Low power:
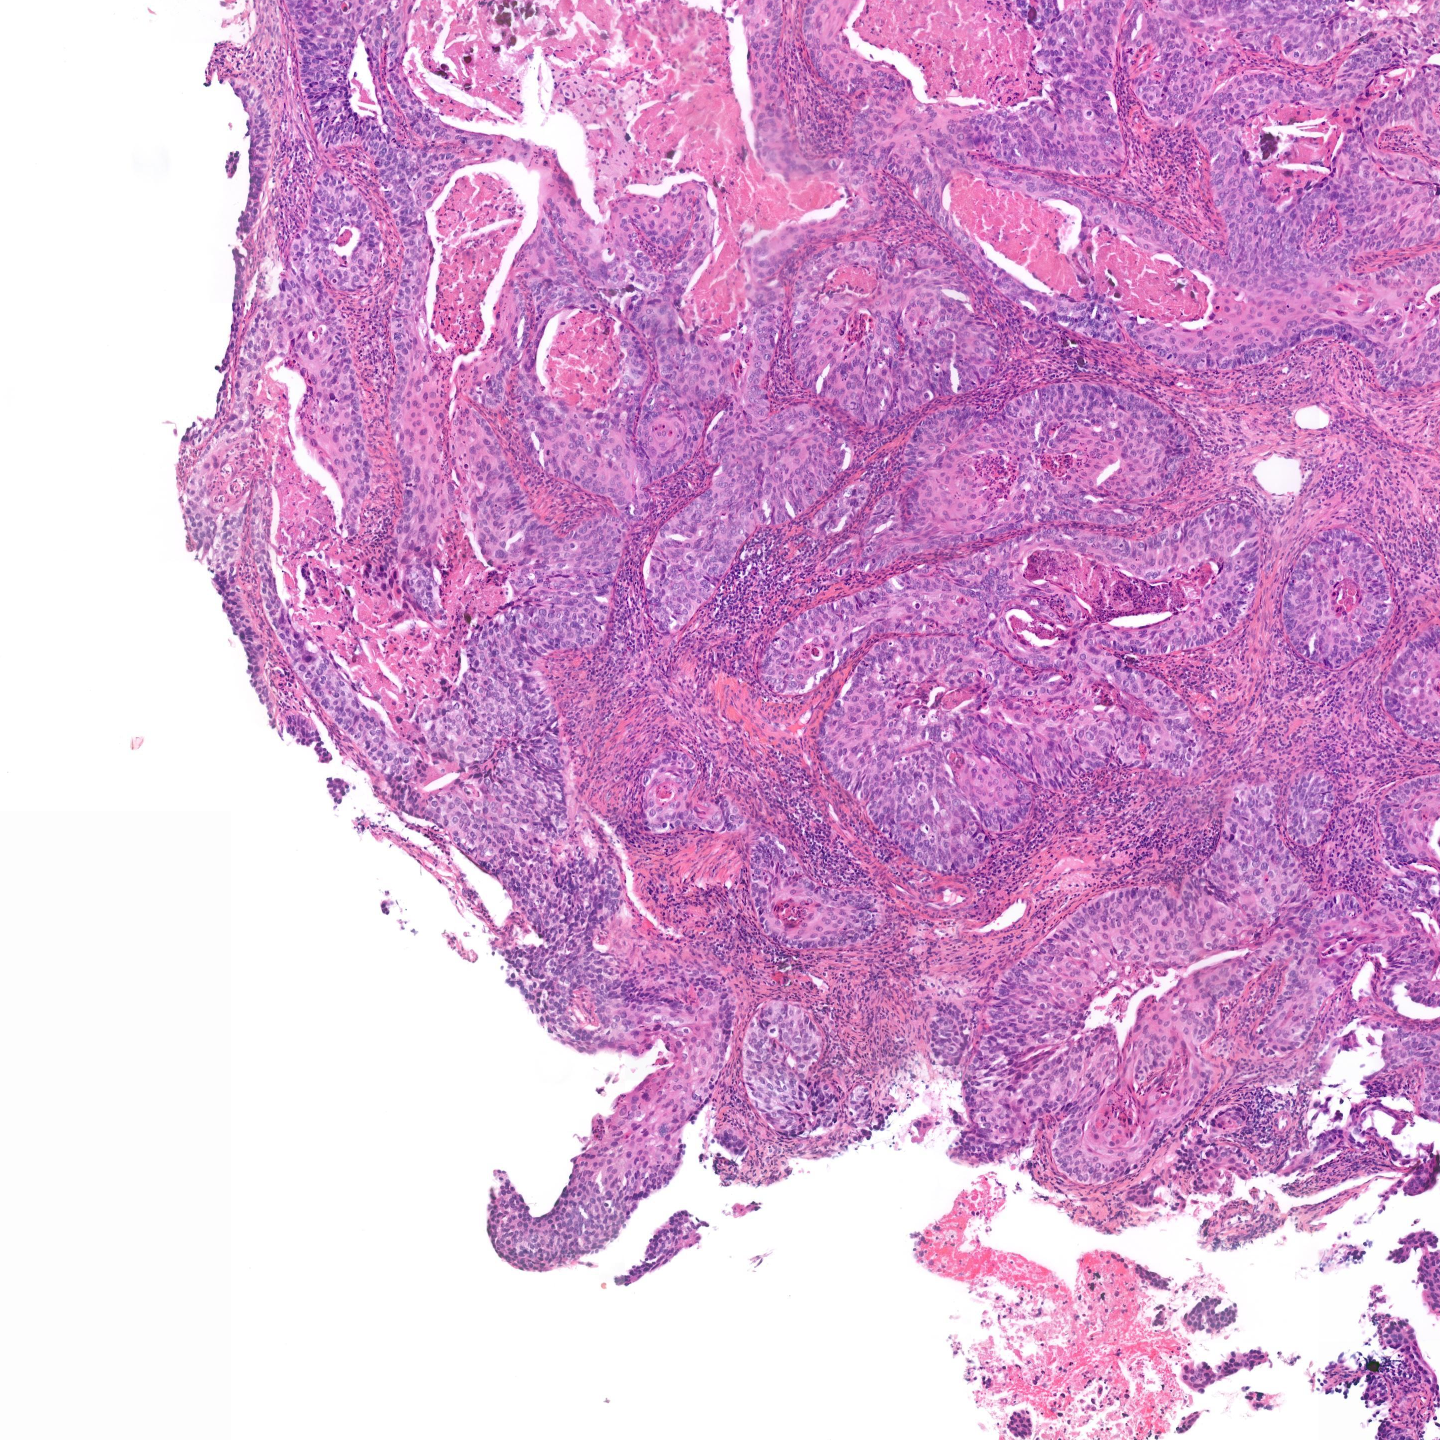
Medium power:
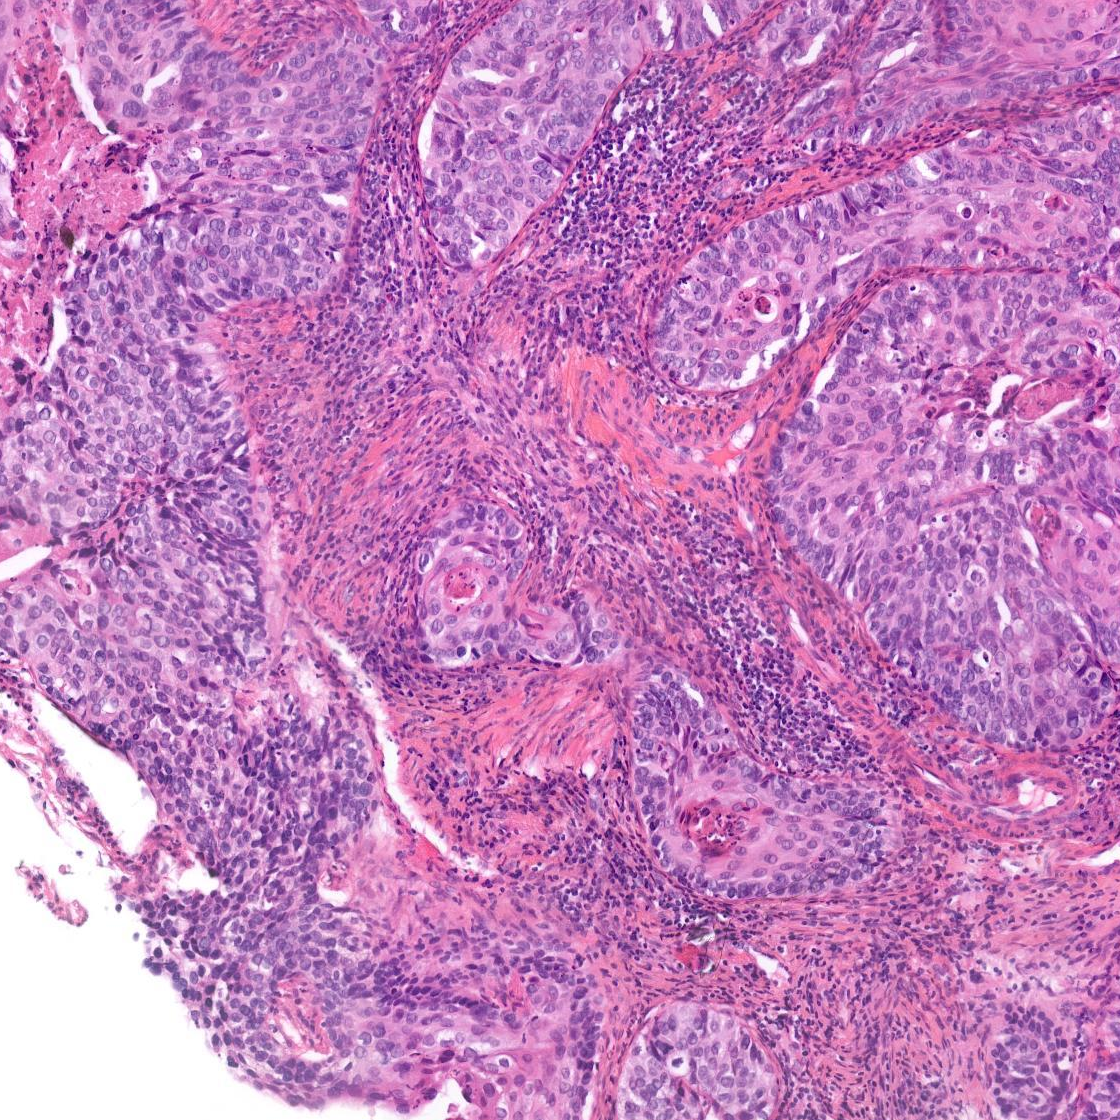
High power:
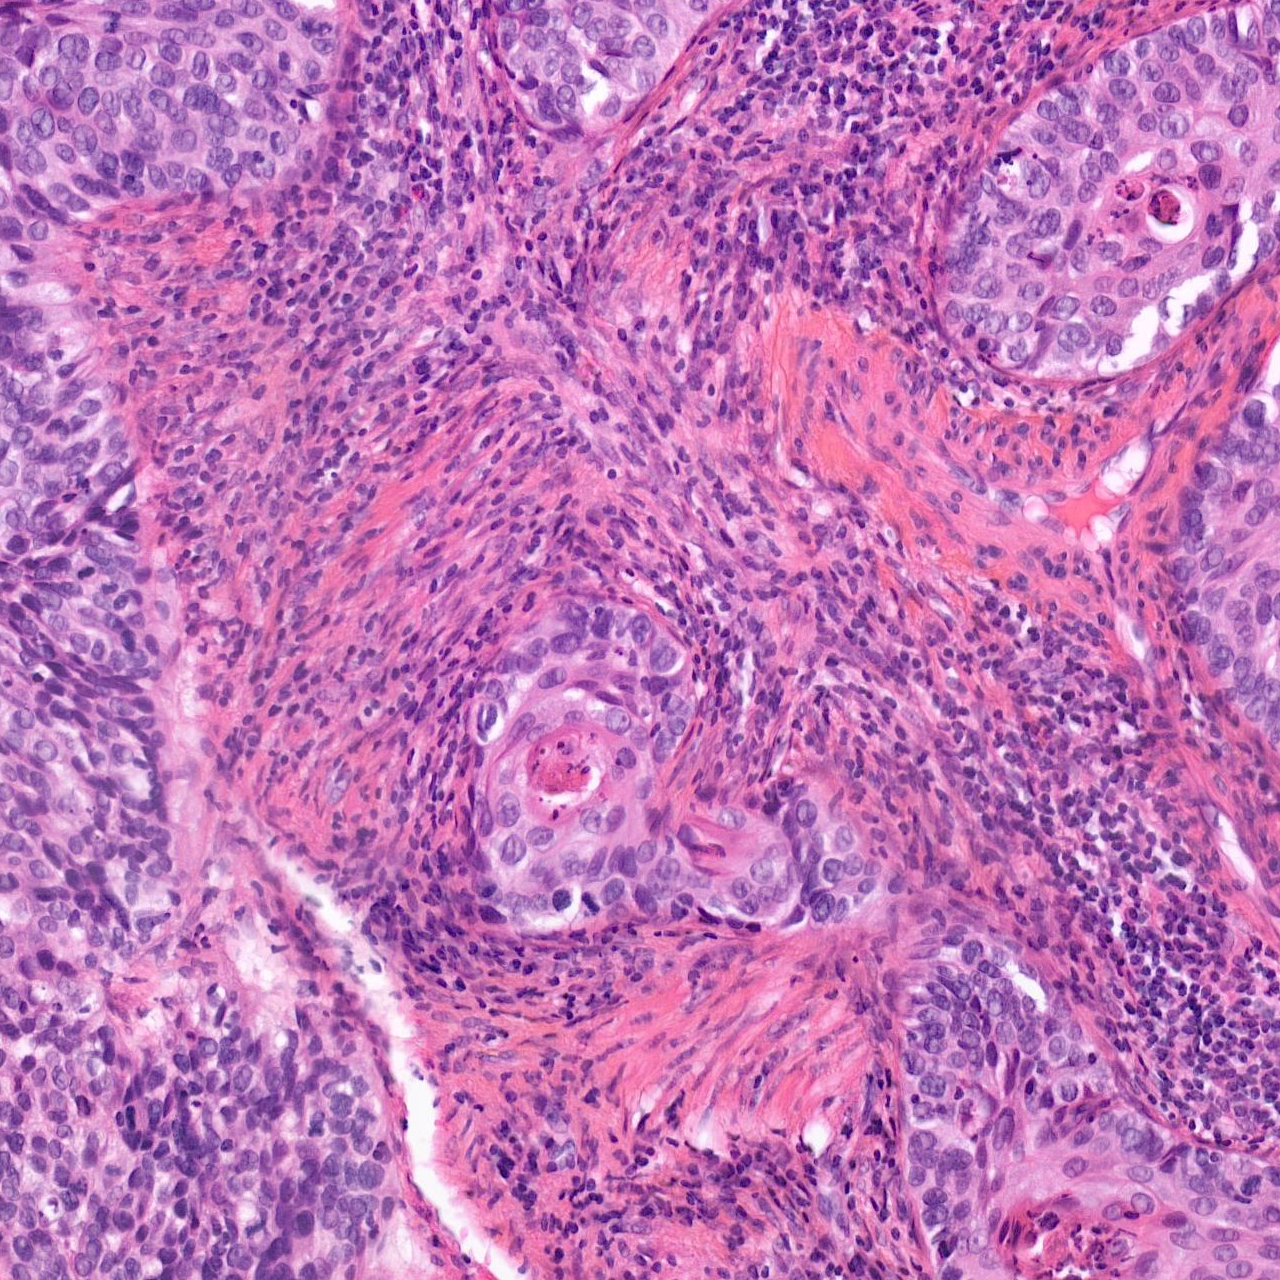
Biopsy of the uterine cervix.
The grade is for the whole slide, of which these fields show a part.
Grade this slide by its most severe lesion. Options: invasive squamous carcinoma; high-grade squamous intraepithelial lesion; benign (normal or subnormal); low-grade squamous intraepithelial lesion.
Invasive squamous carcinoma.